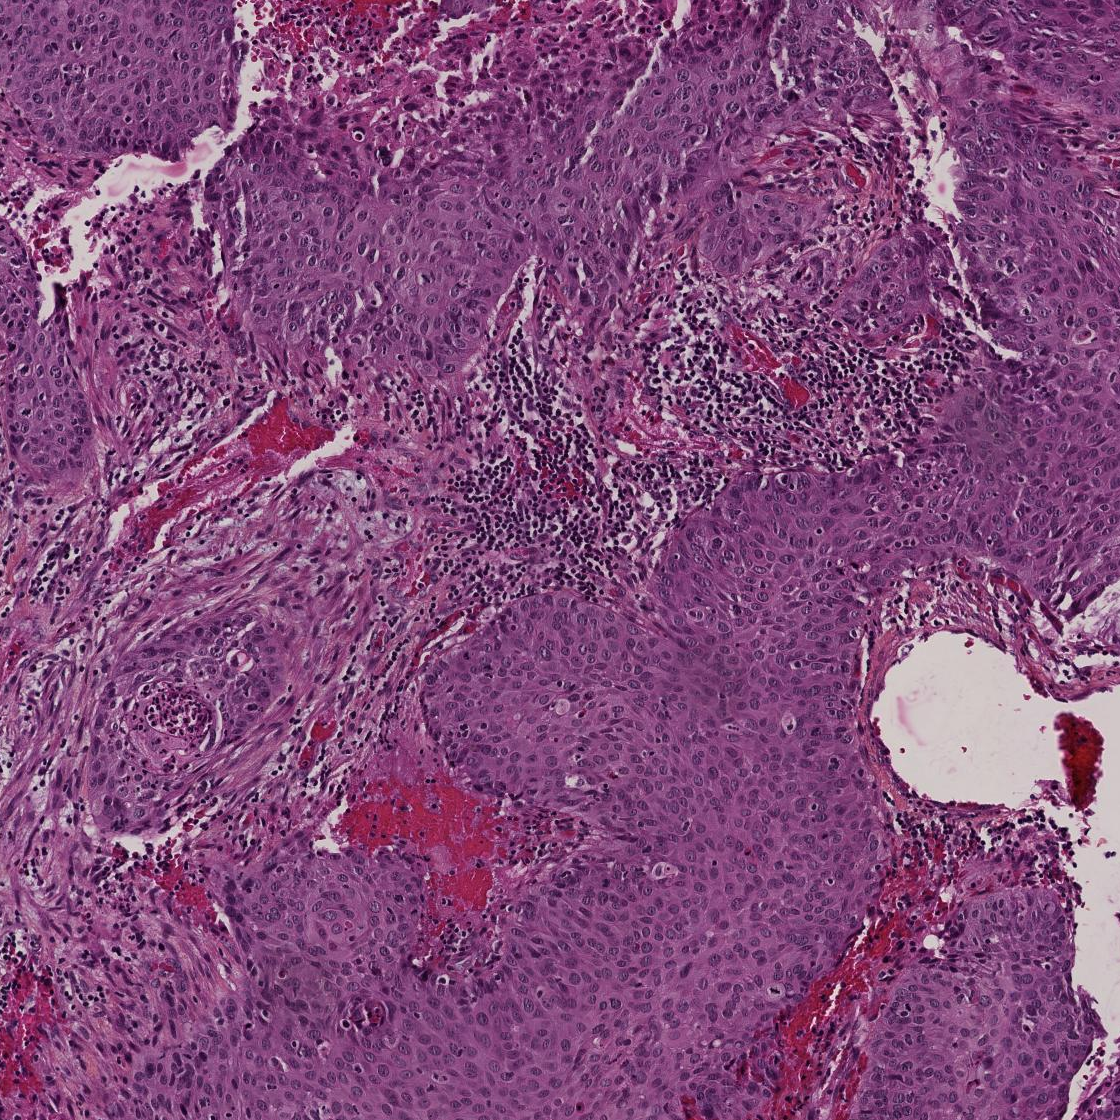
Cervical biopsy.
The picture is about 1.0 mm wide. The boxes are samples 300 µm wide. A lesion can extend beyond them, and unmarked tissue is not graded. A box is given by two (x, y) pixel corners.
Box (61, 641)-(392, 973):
Invasive squamous carcinoma.
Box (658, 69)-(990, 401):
Invasive squamous carcinoma.